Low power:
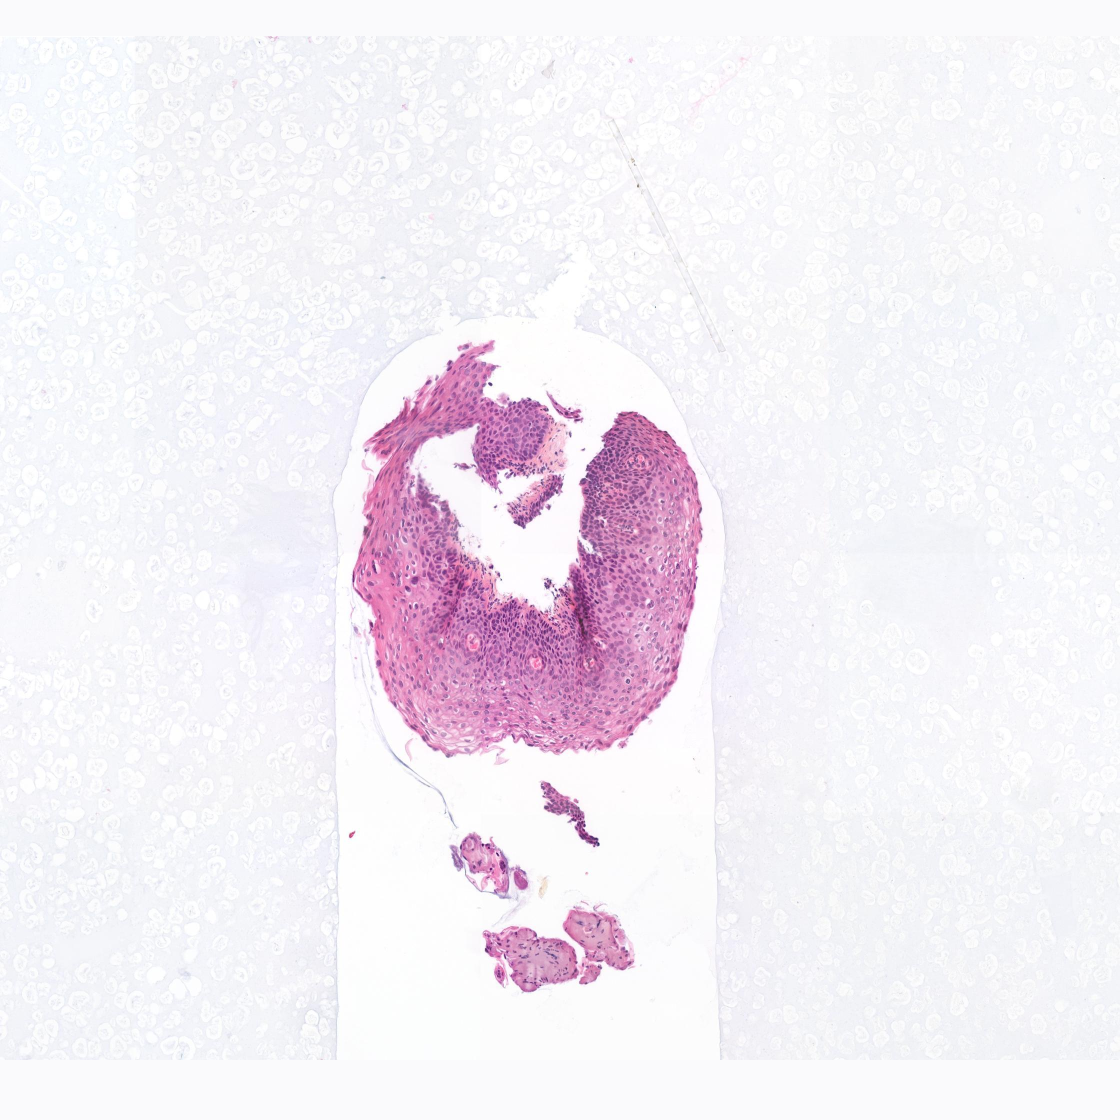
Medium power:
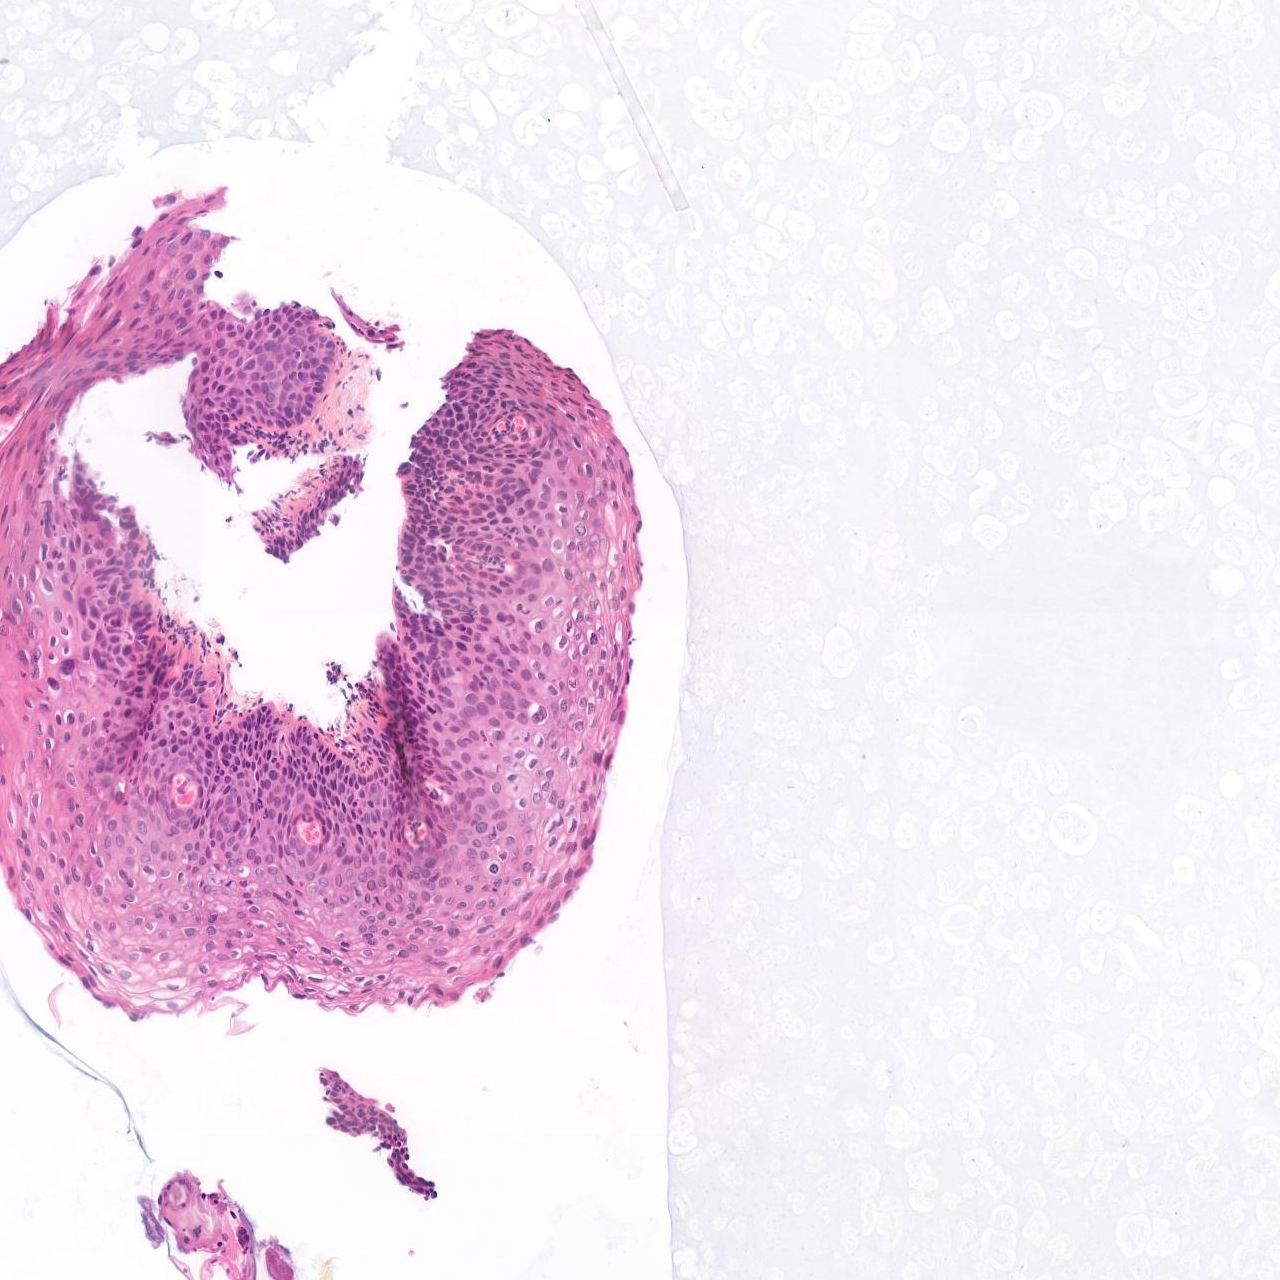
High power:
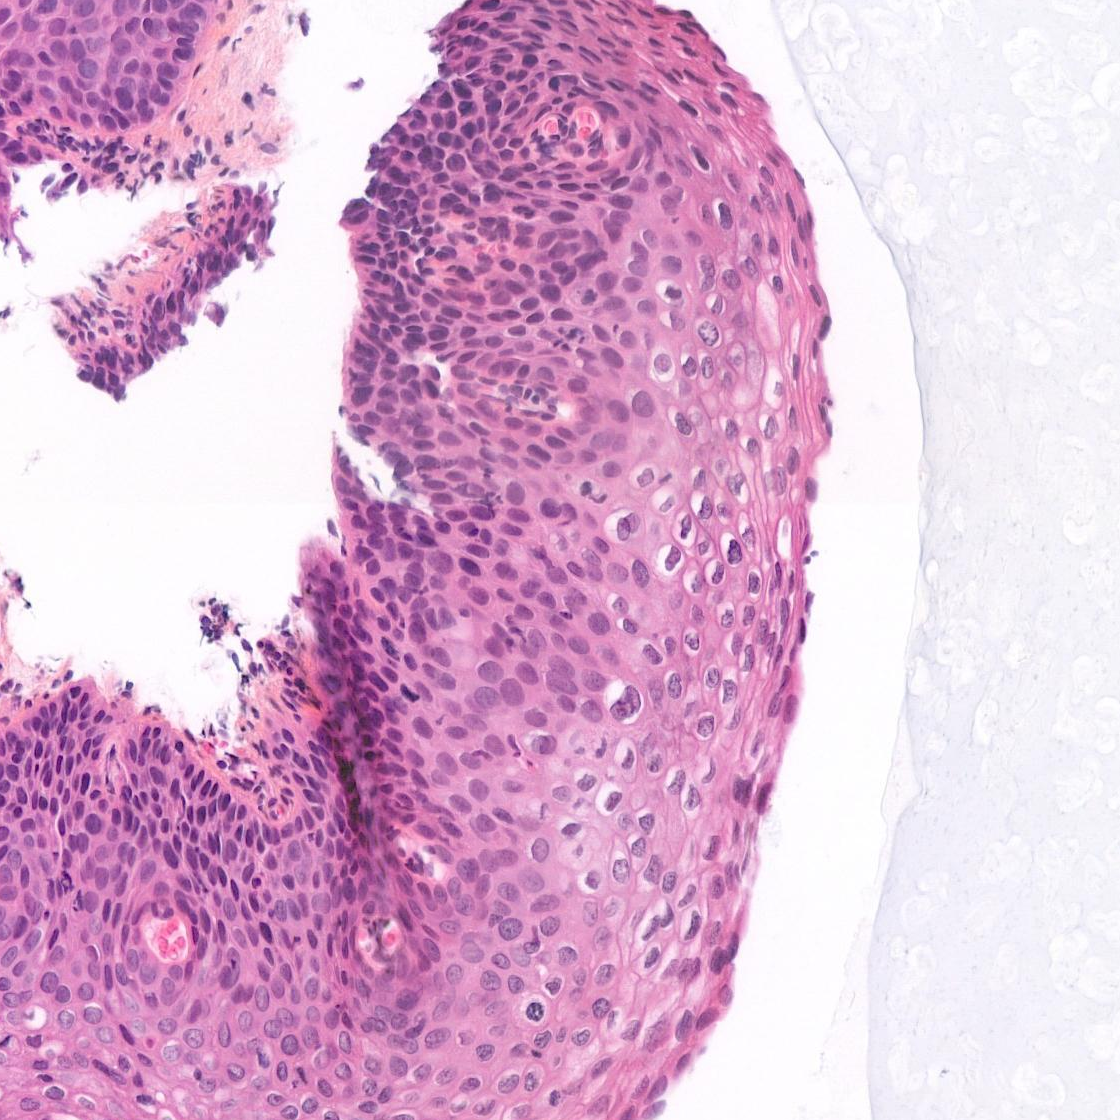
Biopsy of the uterine cervix.
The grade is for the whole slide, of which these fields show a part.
Slide grade: low-grade squamous intraepithelial lesion.